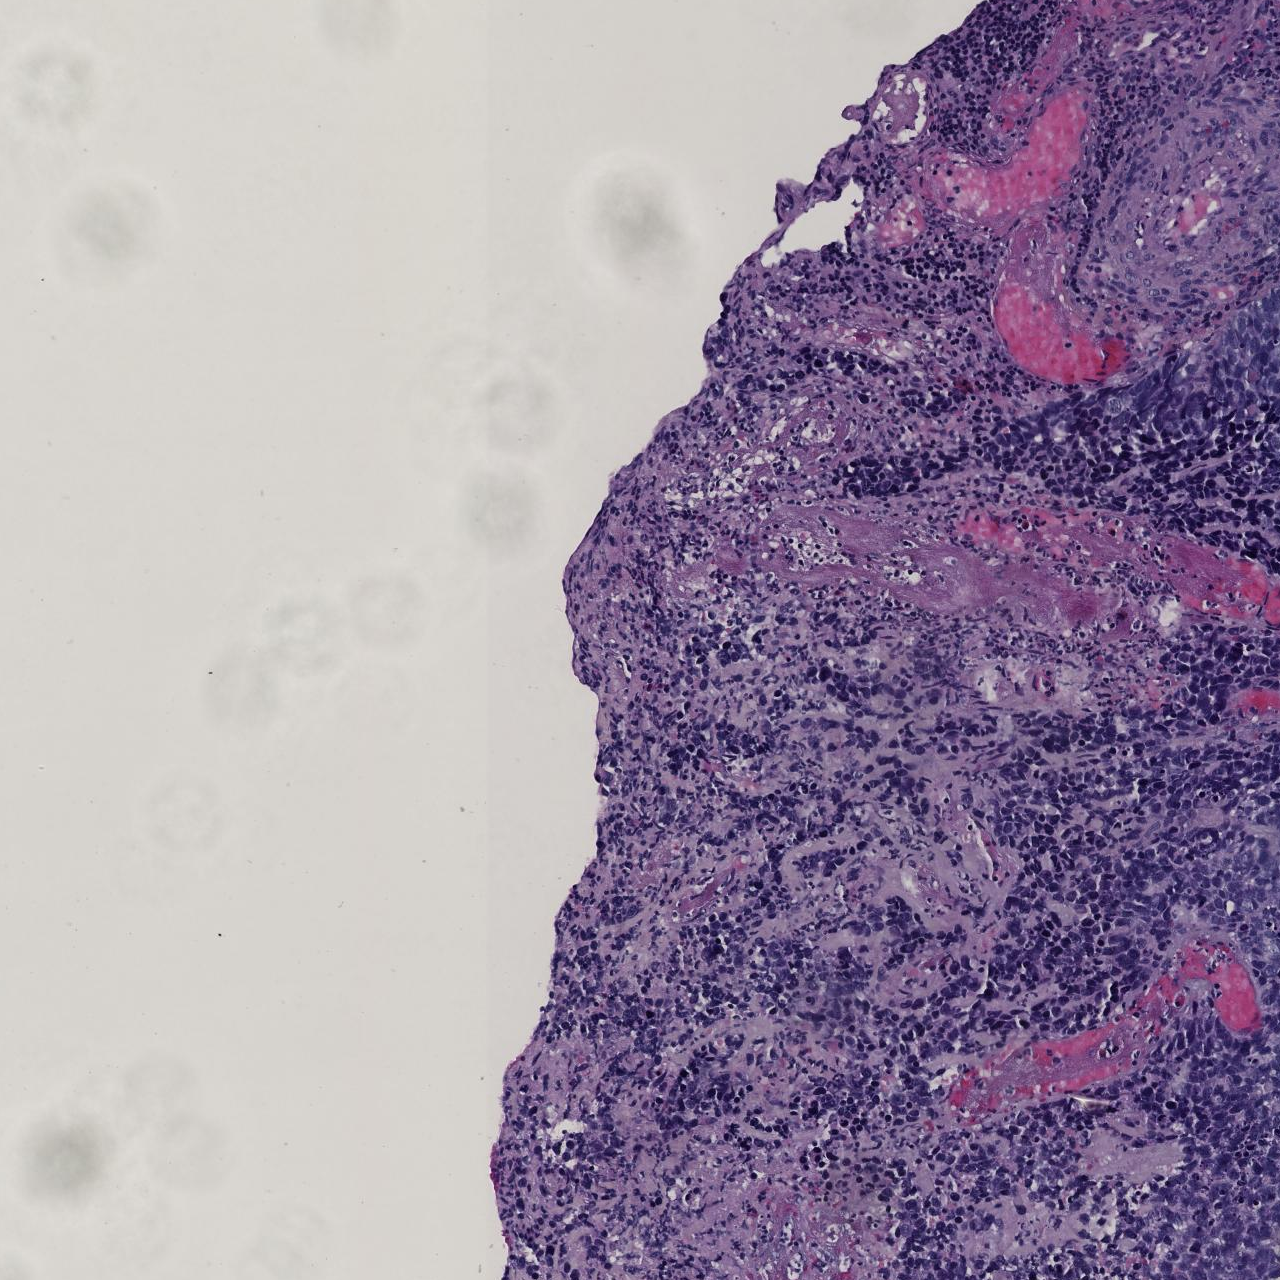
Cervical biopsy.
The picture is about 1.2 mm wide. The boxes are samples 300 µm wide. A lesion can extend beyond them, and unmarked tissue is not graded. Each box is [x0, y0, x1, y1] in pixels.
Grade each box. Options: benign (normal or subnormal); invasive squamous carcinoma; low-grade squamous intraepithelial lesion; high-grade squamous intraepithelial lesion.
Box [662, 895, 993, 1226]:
Invasive squamous carcinoma.